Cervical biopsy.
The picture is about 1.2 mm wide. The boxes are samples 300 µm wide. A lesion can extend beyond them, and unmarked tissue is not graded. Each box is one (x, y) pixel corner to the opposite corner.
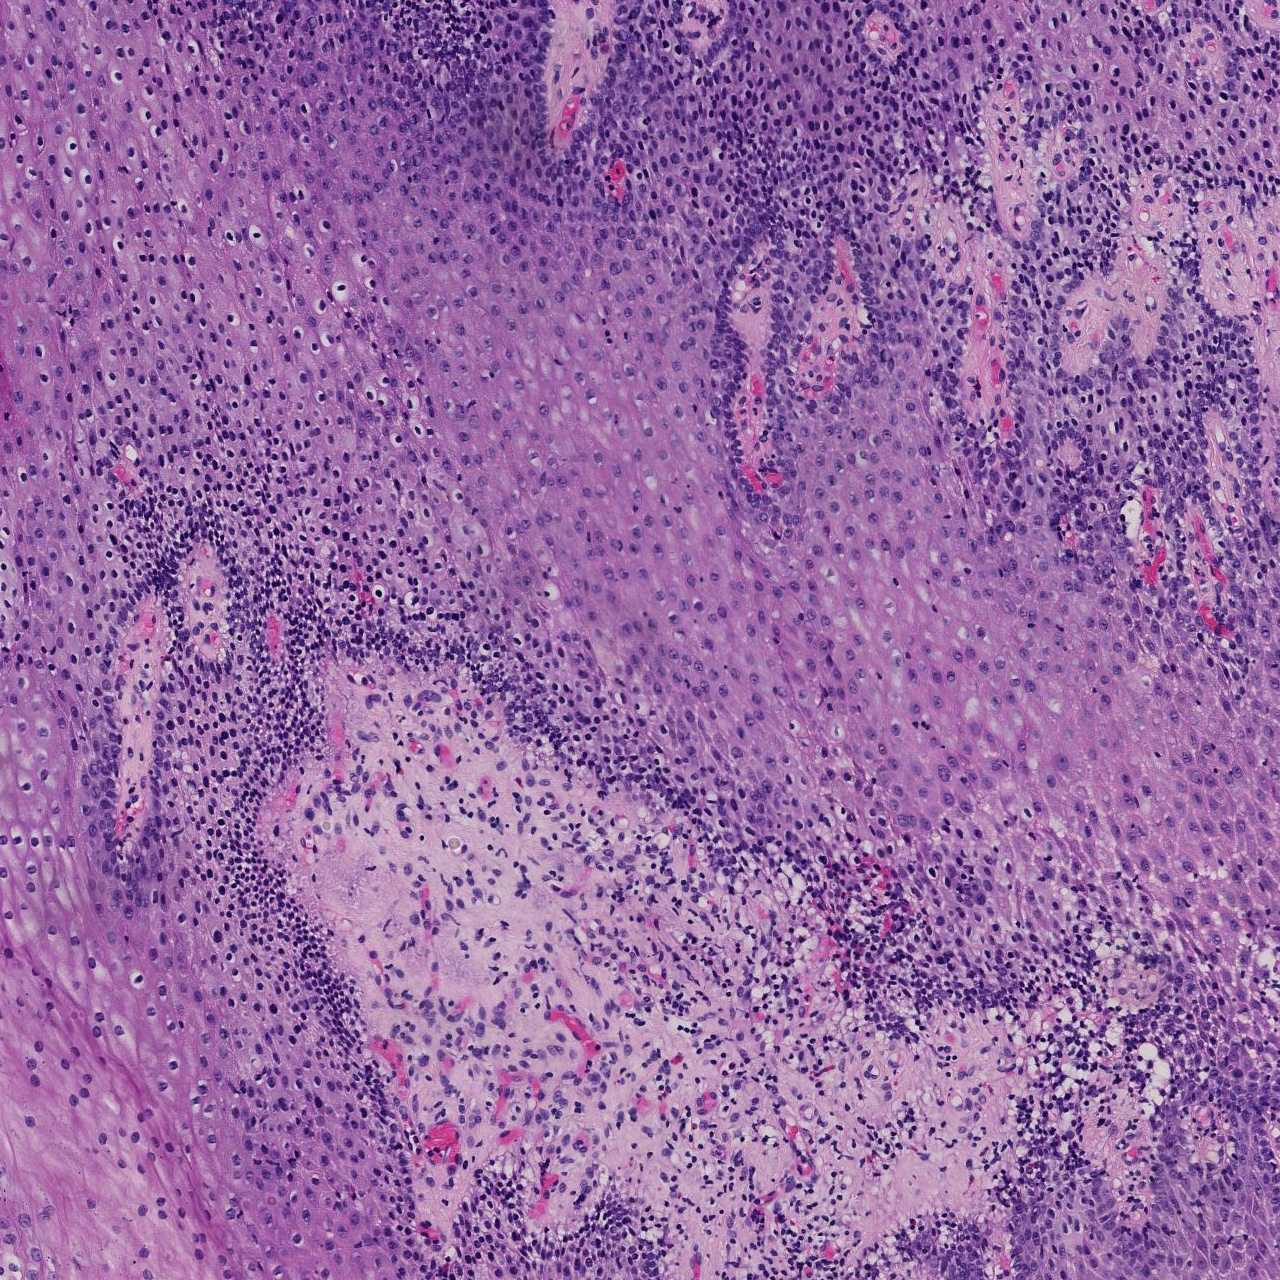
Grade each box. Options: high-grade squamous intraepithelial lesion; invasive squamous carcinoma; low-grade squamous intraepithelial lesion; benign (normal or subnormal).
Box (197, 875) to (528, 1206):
Benign (normal or subnormal).
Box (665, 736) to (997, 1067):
Benign (normal or subnormal).